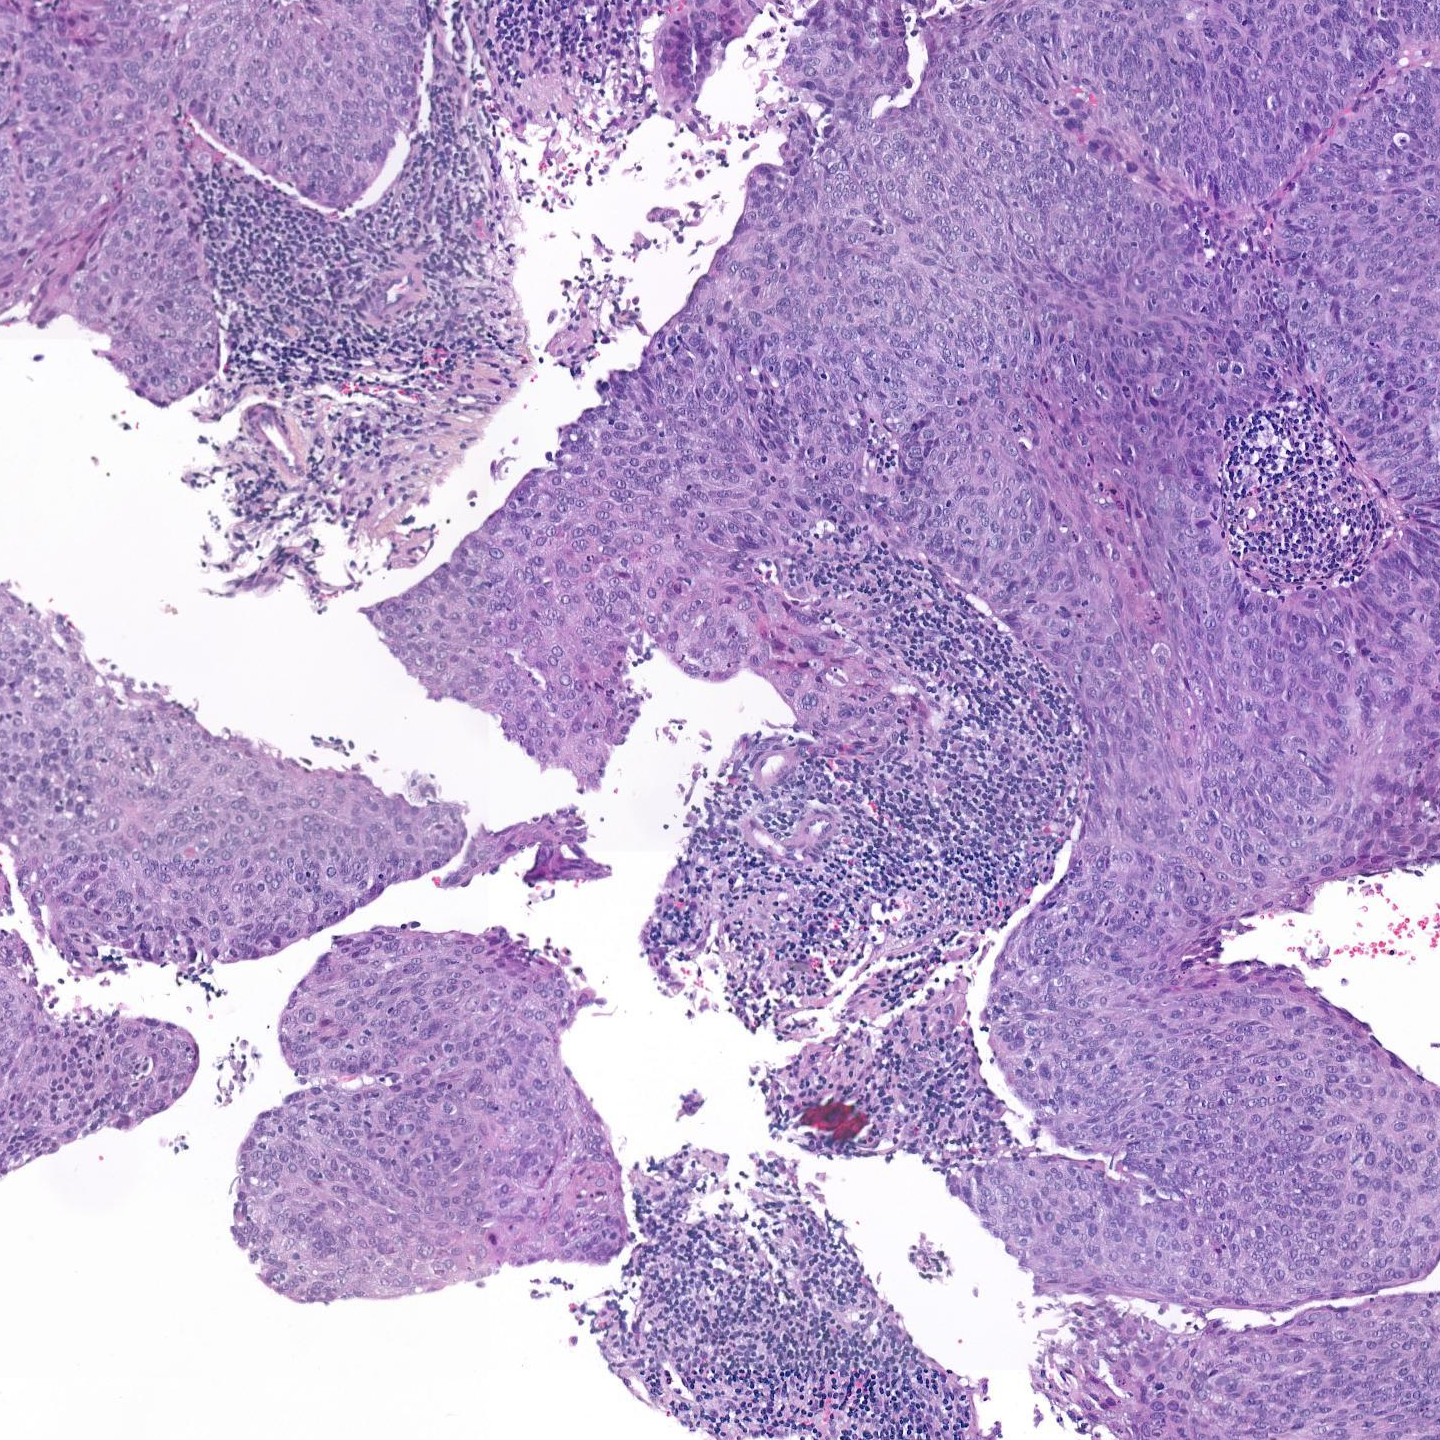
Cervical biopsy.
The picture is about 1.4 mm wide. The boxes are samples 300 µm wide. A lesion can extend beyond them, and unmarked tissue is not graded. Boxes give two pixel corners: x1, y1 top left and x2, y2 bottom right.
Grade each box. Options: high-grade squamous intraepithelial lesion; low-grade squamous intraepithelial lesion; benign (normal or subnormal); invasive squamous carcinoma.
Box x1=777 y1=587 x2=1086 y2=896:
Invasive squamous carcinoma.